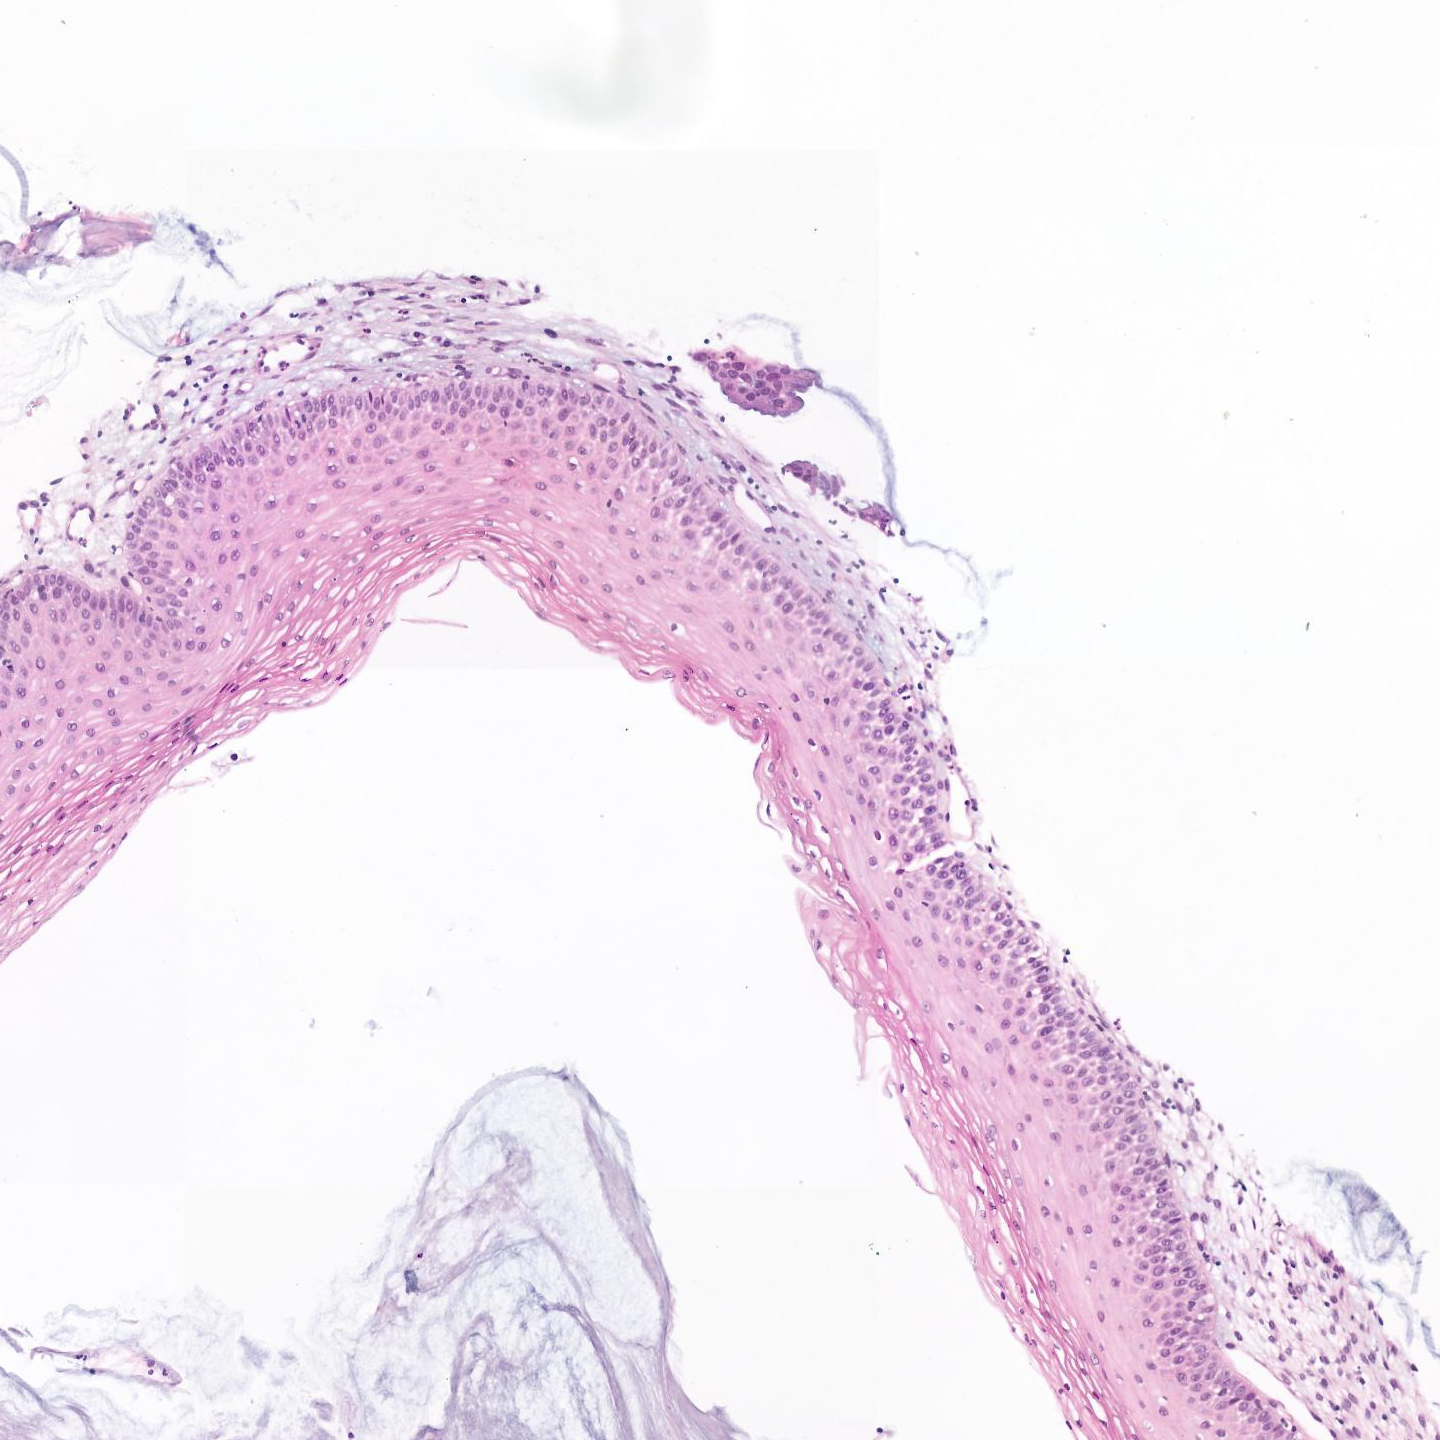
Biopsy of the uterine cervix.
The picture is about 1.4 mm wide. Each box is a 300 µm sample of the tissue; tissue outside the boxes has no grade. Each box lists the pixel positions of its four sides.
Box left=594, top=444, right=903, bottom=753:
Benign (normal or subnormal).
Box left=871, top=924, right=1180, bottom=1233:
Benign (normal or subnormal).
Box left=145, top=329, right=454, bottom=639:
Benign (normal or subnormal).